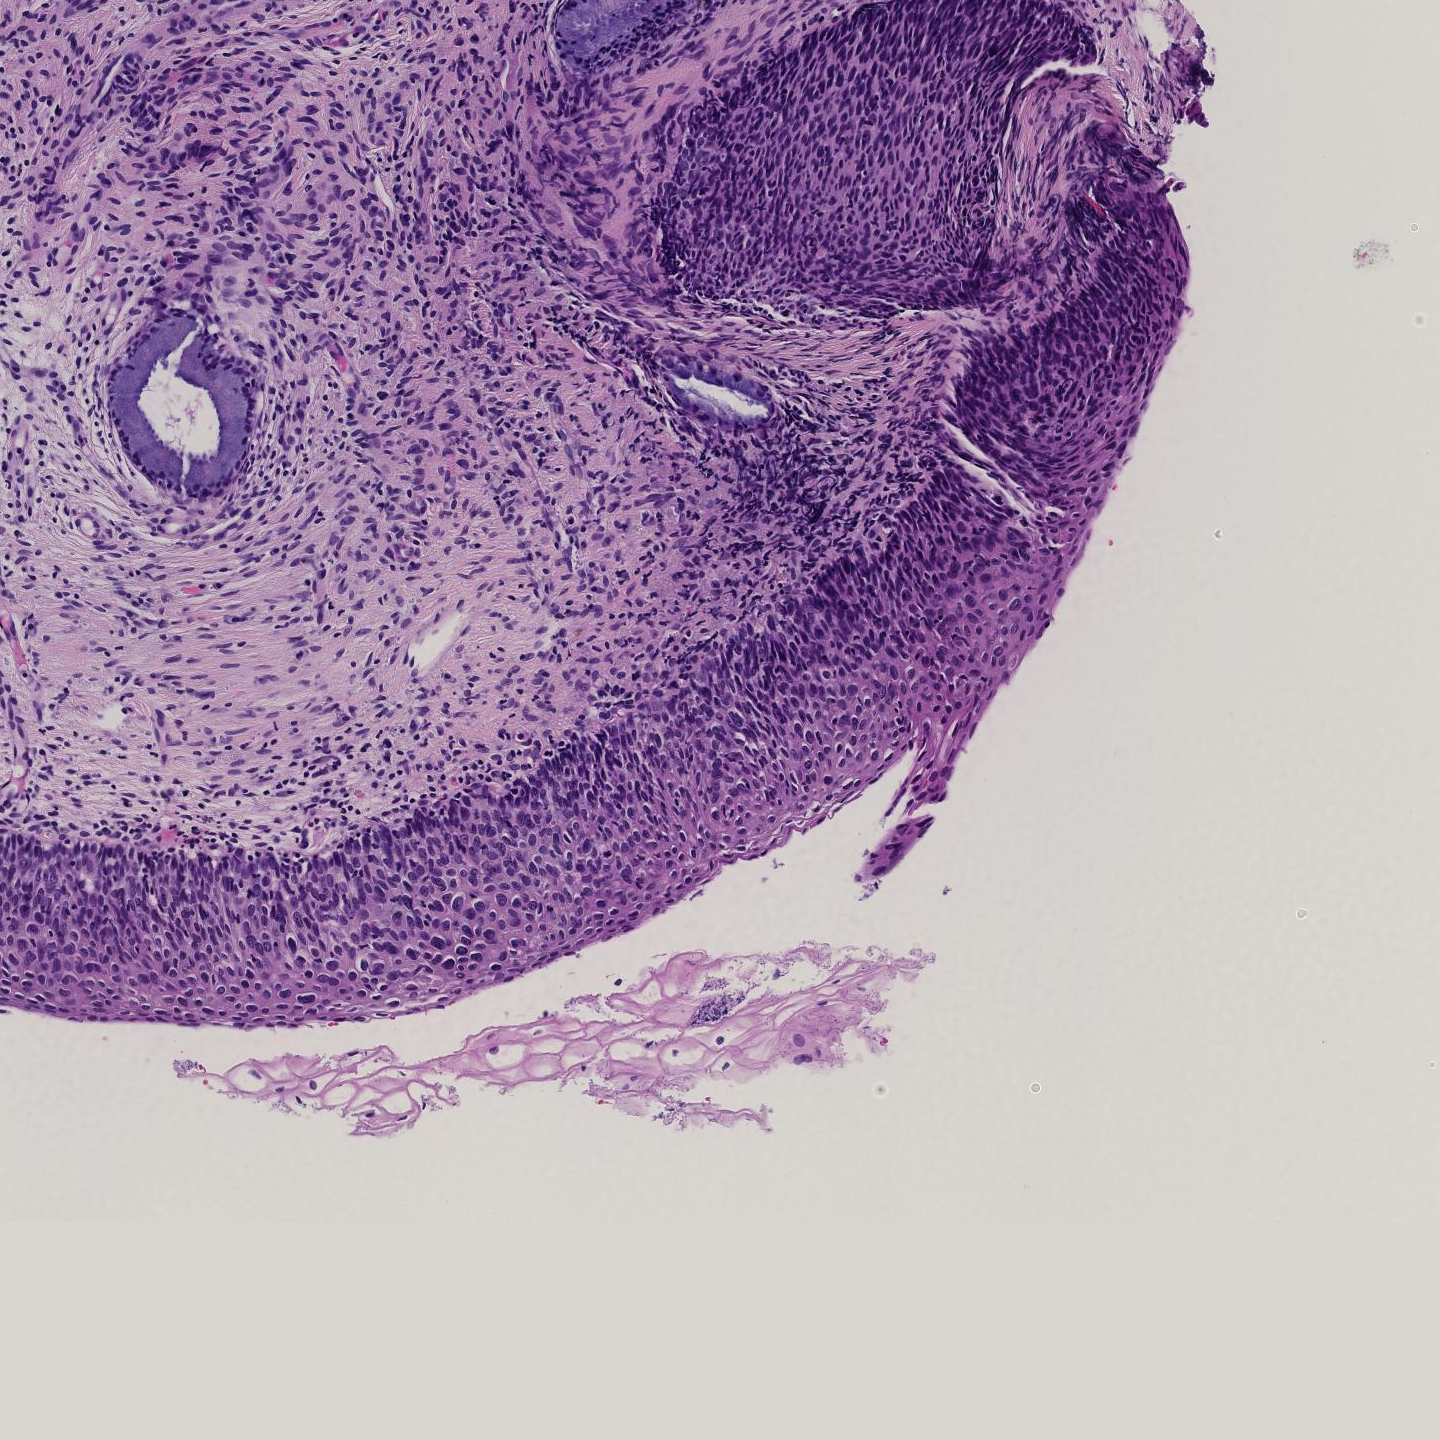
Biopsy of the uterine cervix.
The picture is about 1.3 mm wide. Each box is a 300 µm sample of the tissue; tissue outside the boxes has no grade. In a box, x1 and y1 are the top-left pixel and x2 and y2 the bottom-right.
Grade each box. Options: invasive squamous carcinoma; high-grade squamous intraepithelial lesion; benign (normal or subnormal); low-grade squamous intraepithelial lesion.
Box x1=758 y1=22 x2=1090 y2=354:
High-grade squamous intraepithelial lesion.
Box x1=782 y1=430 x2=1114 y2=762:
High-grade squamous intraepithelial lesion.
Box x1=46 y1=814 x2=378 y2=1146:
High-grade squamous intraepithelial lesion.